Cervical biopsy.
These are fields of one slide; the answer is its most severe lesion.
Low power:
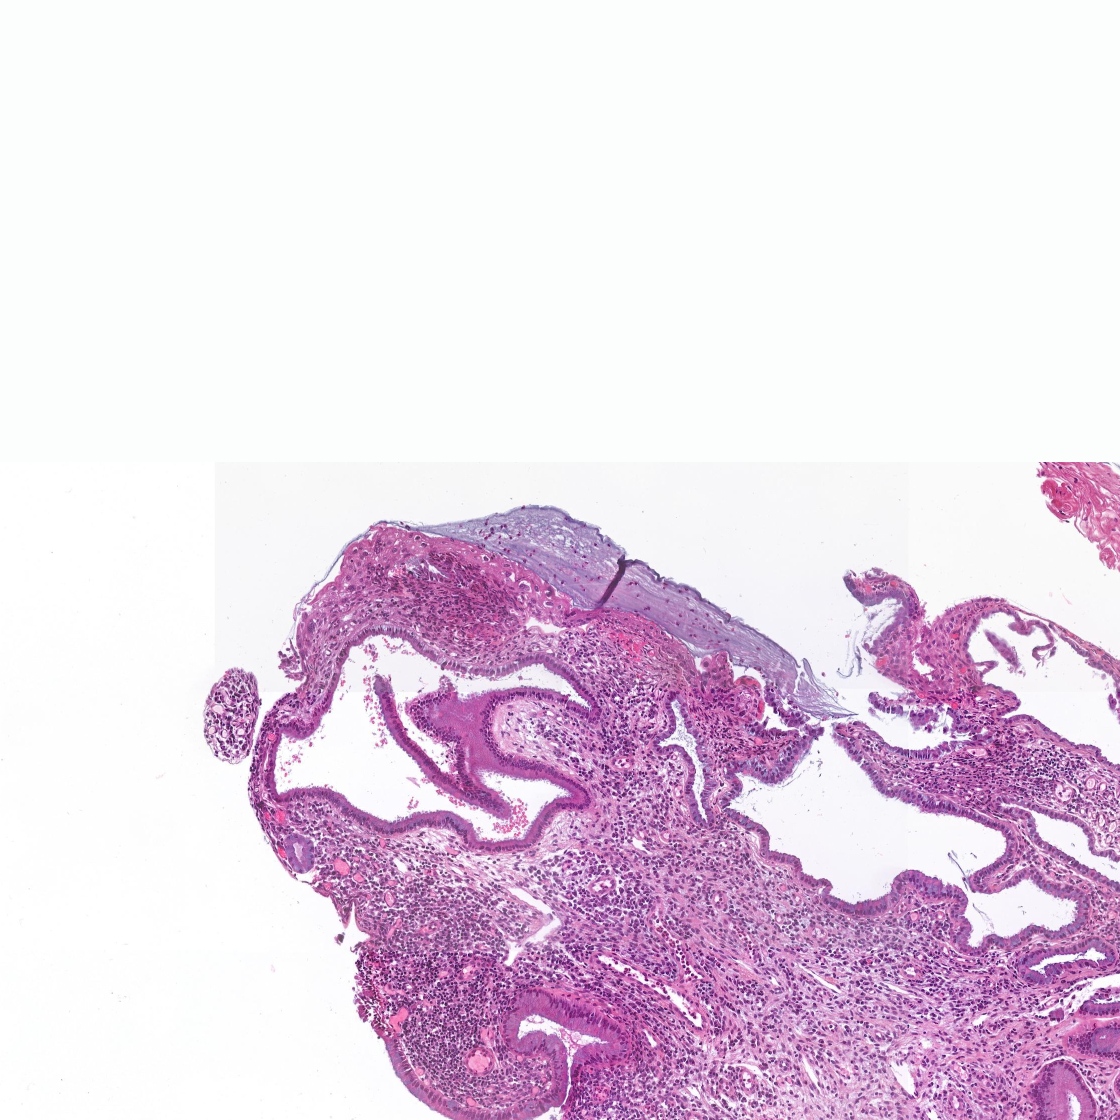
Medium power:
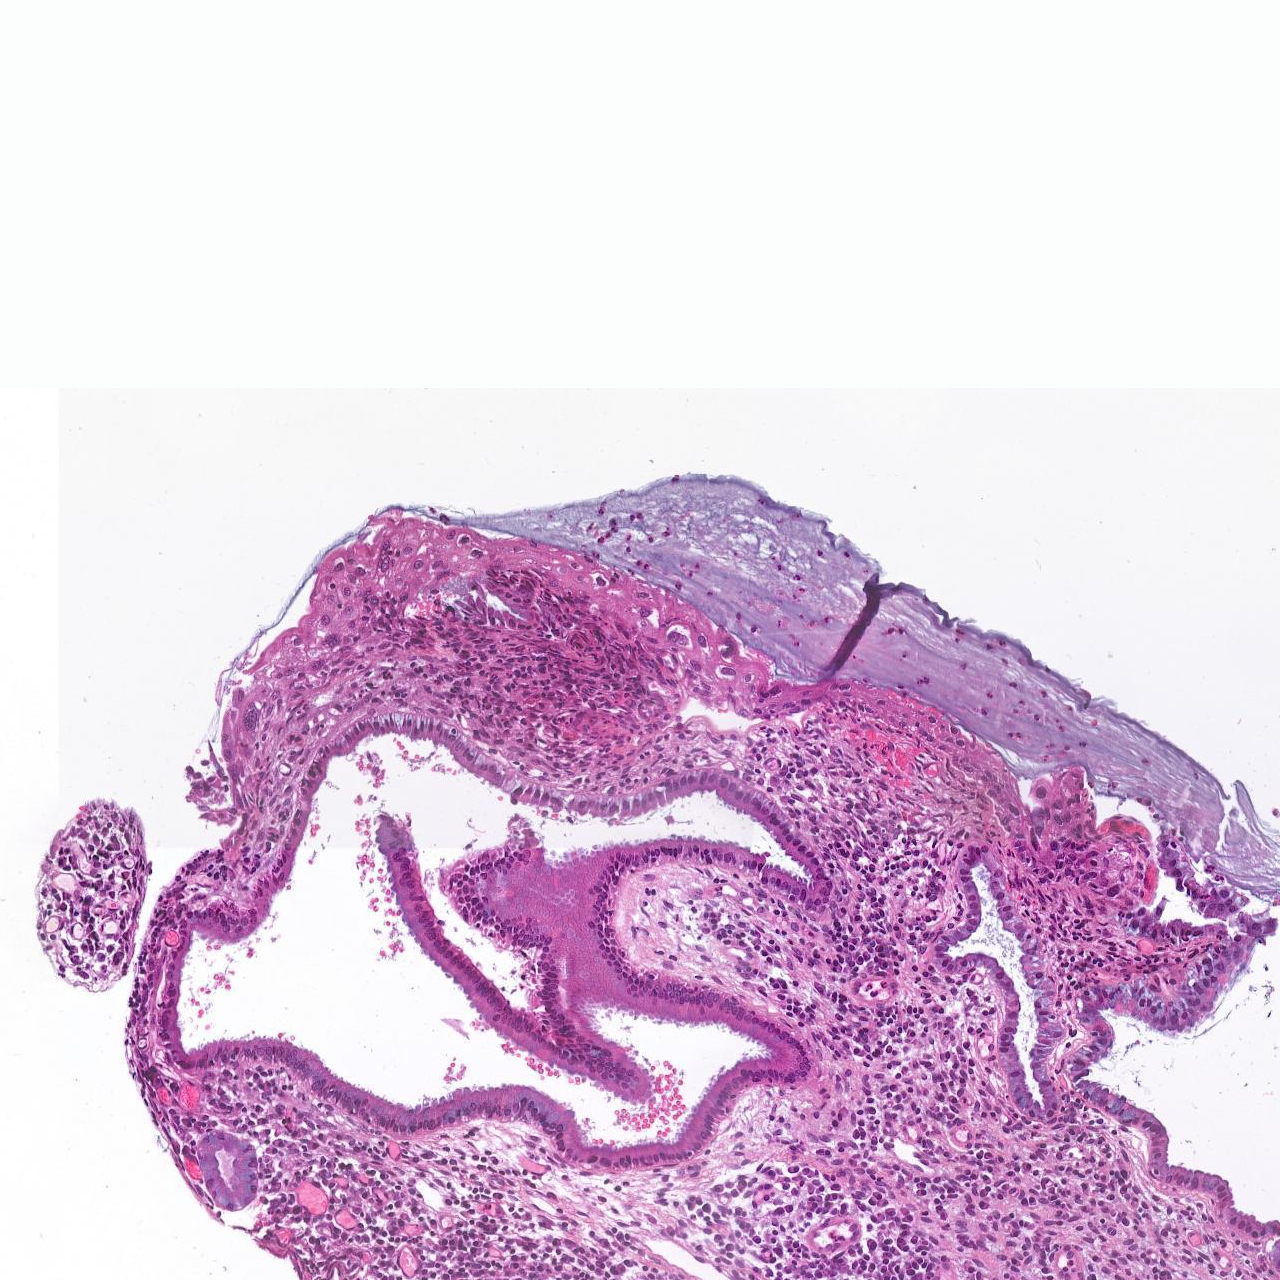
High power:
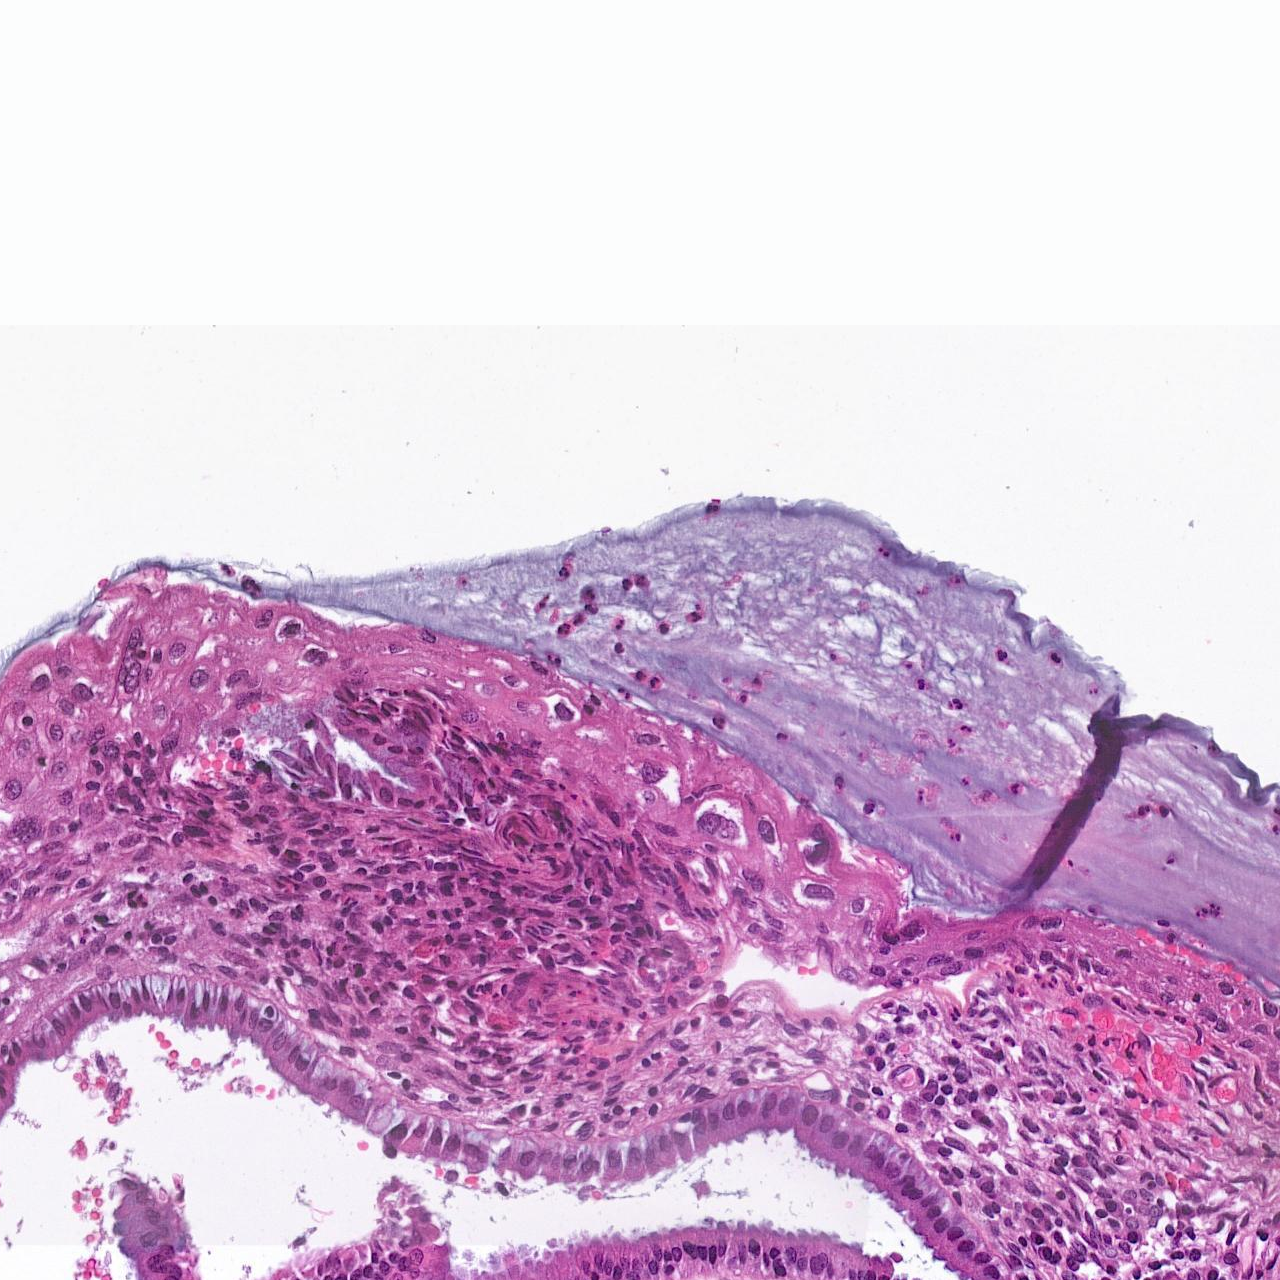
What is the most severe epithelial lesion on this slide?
Slide grade: LSIL (low-grade squamous intraepithelial lesion).